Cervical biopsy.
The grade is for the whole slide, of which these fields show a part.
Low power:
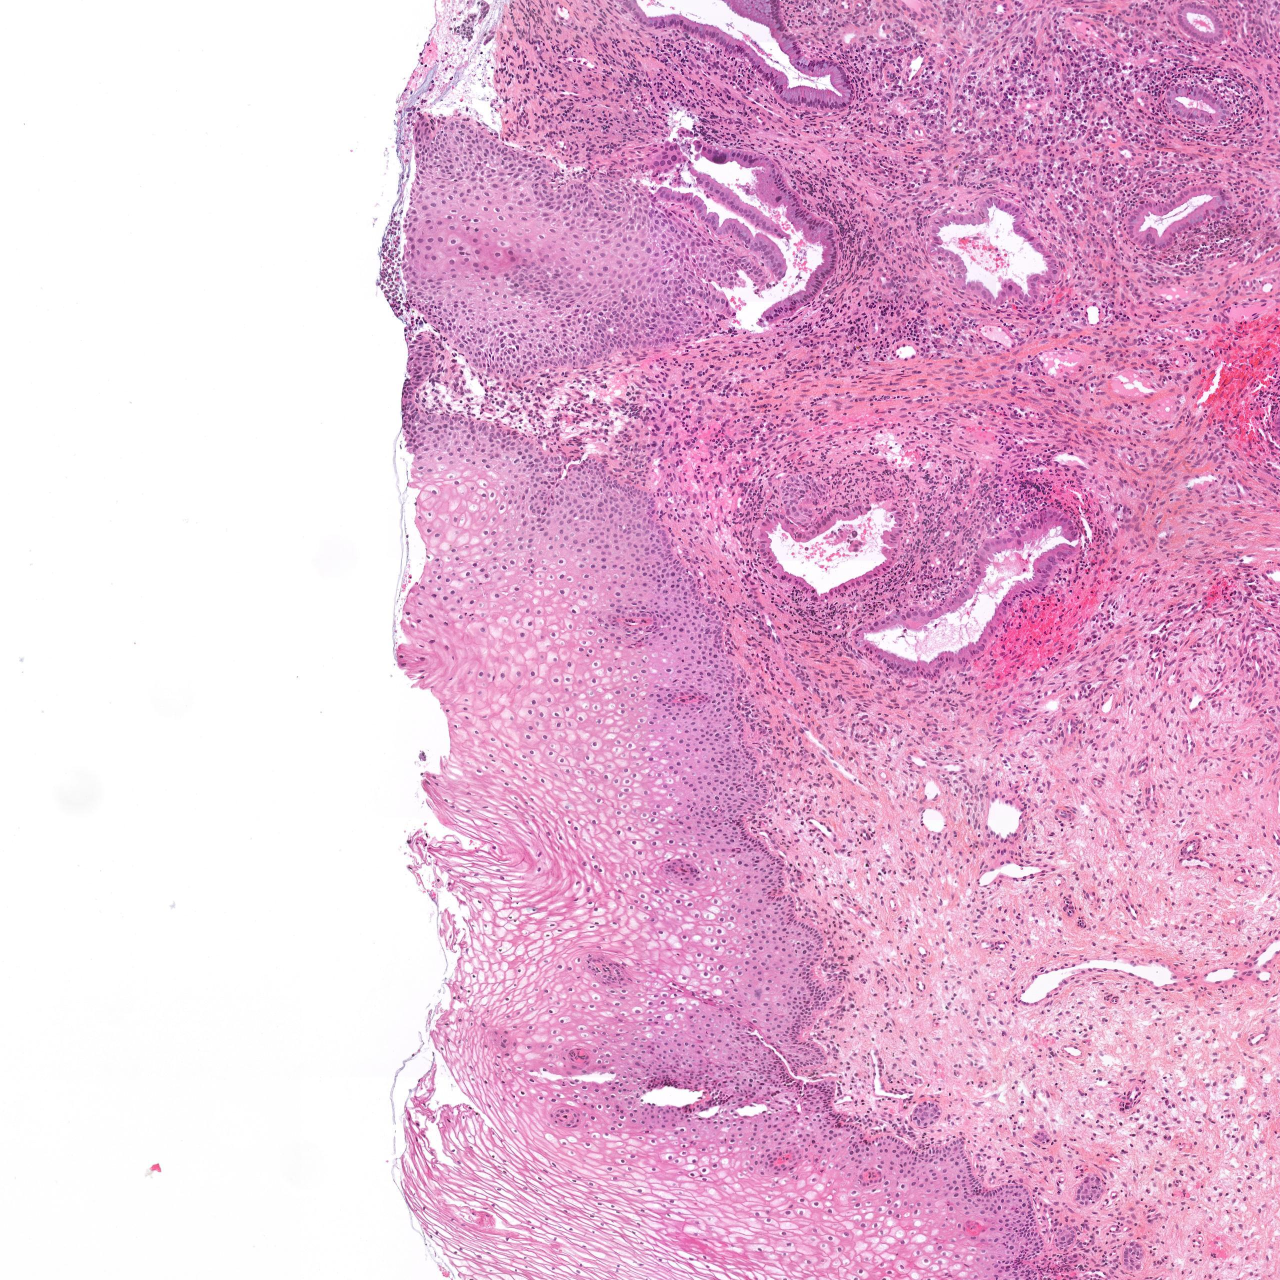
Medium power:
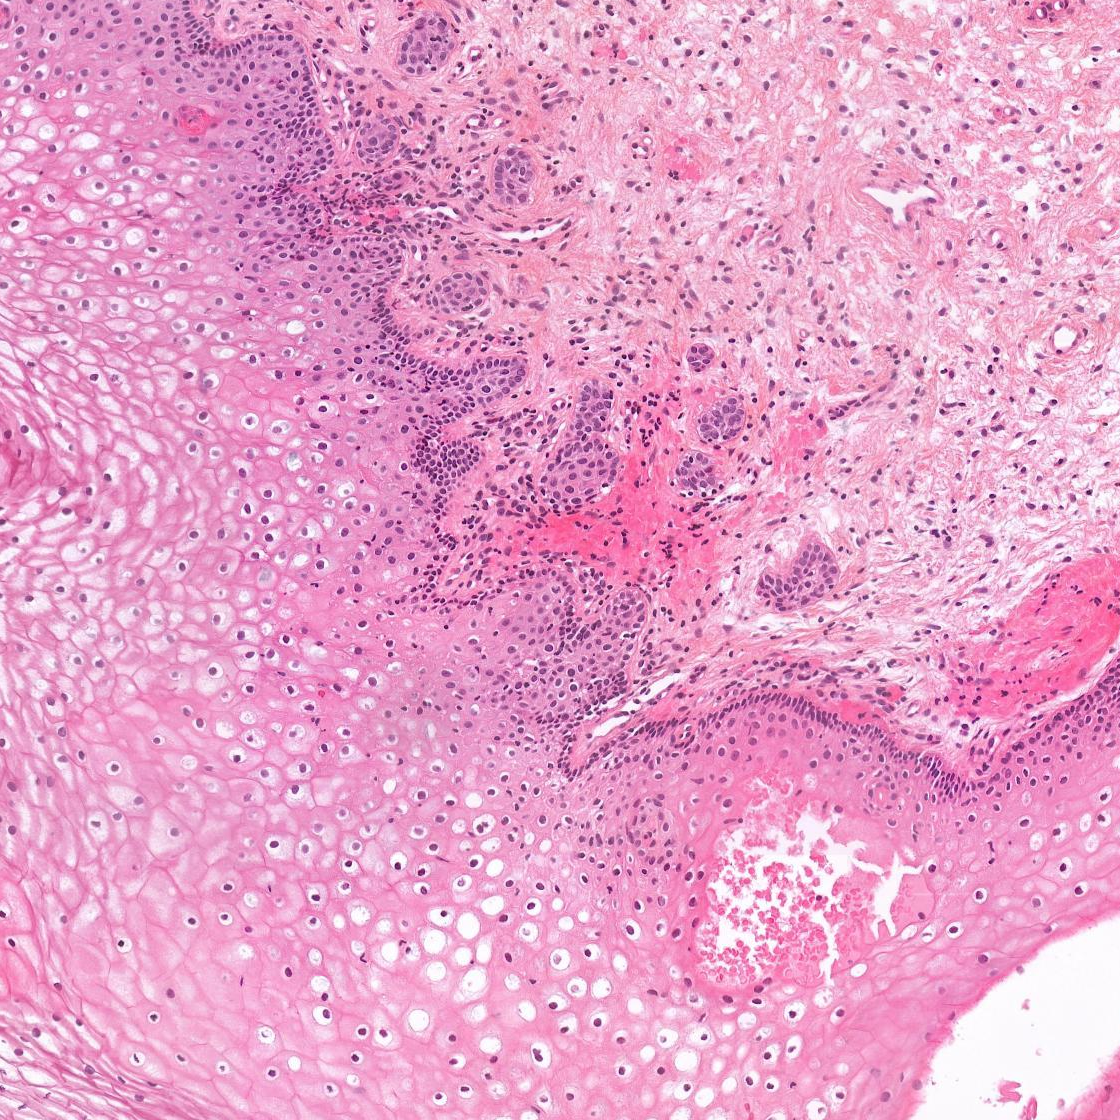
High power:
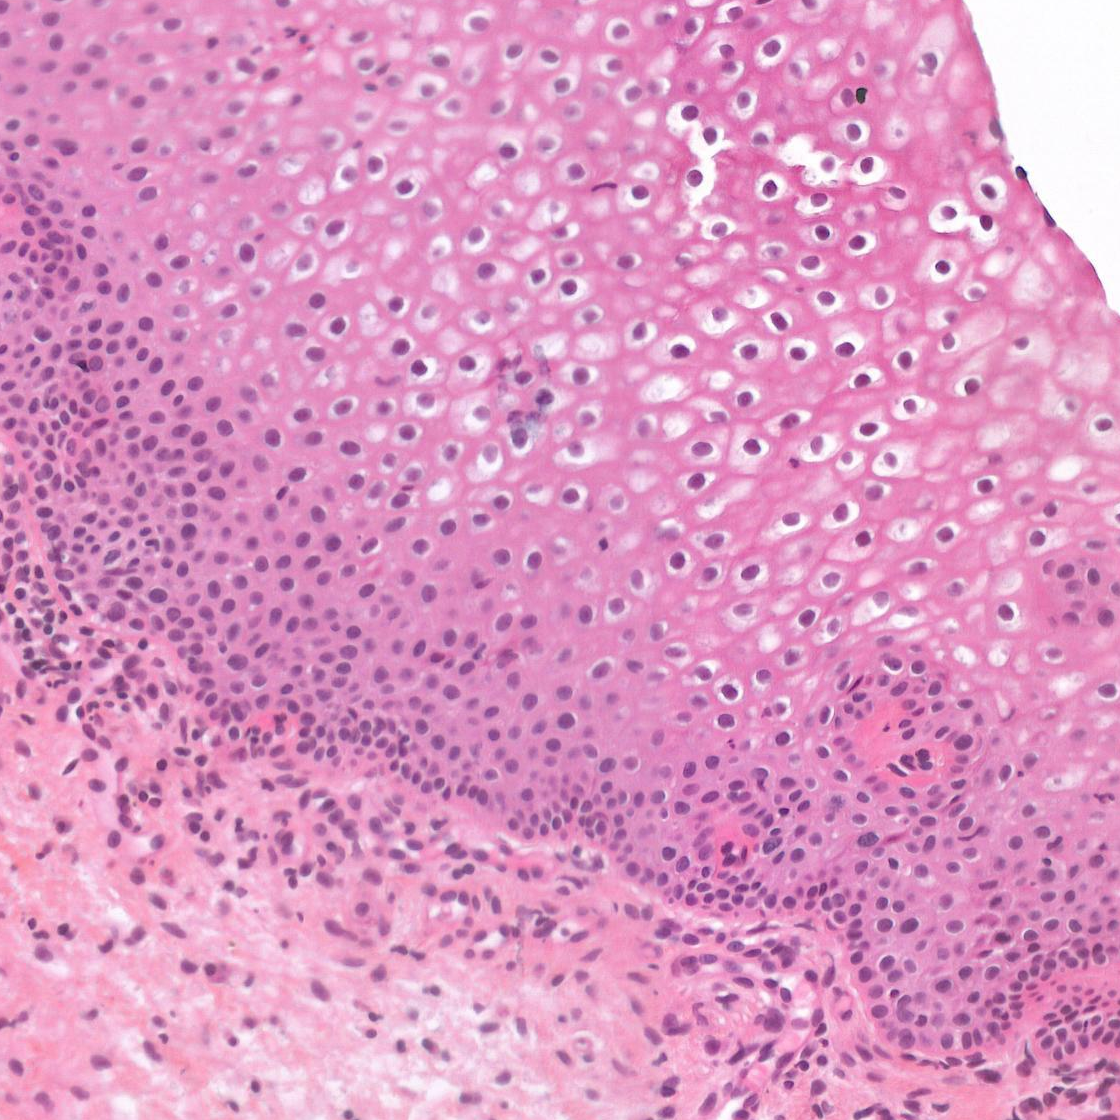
Most severe finding on the slide: benign (normal or subnormal).